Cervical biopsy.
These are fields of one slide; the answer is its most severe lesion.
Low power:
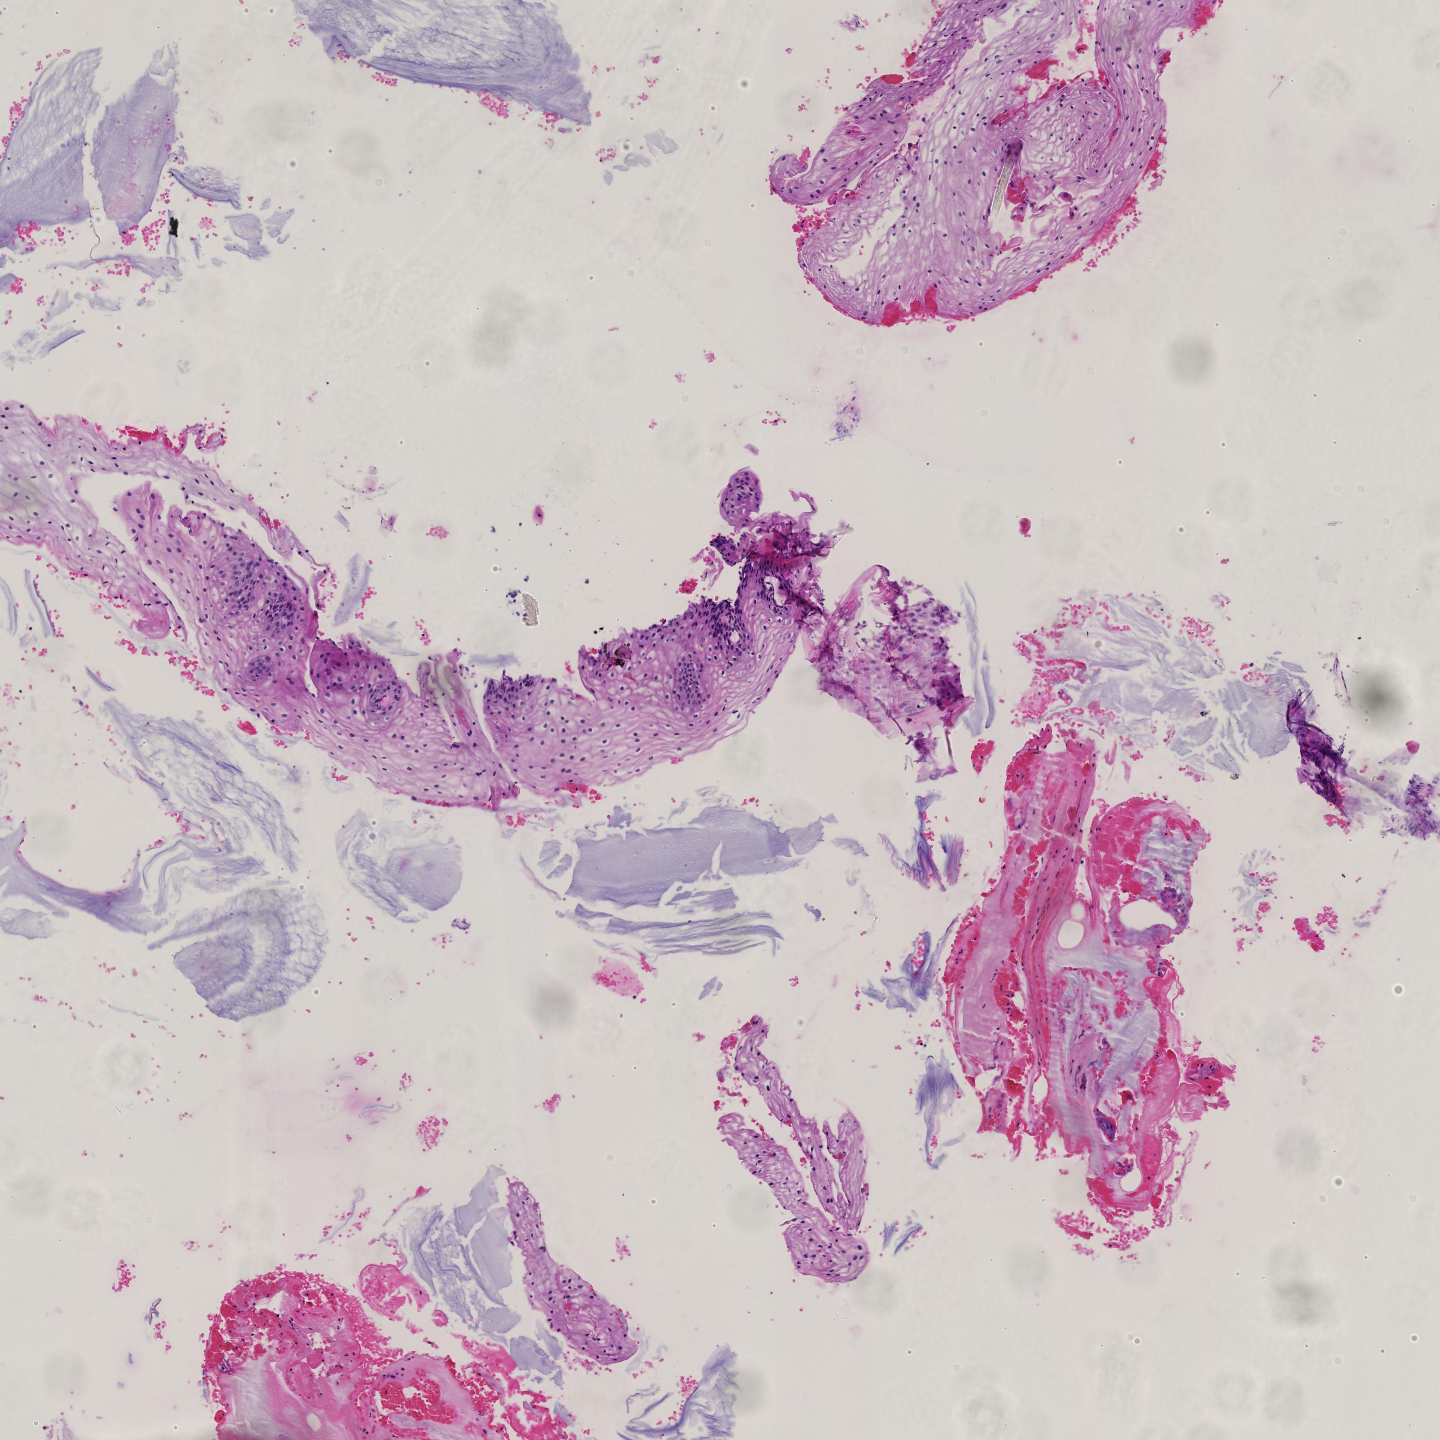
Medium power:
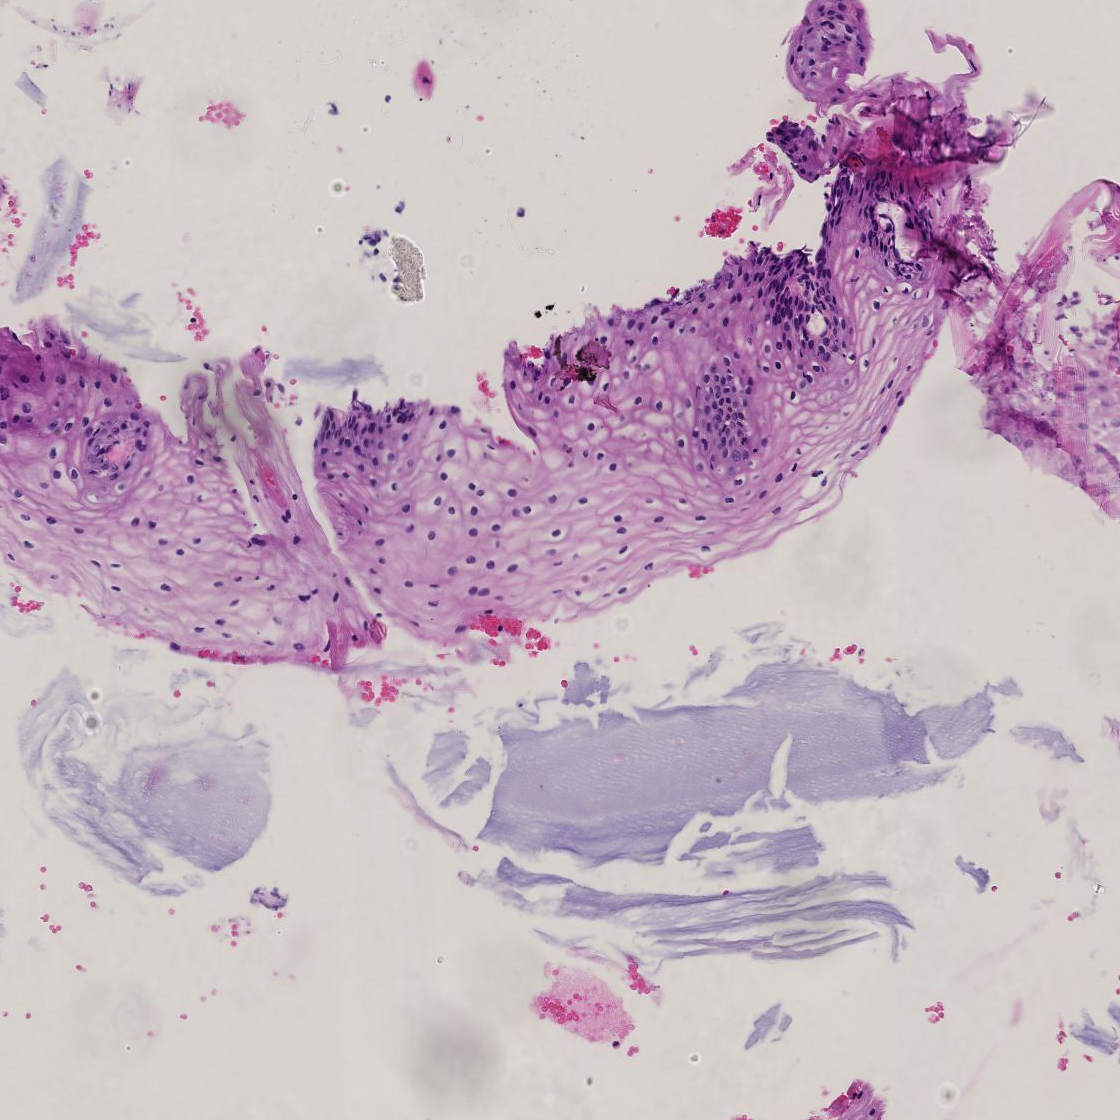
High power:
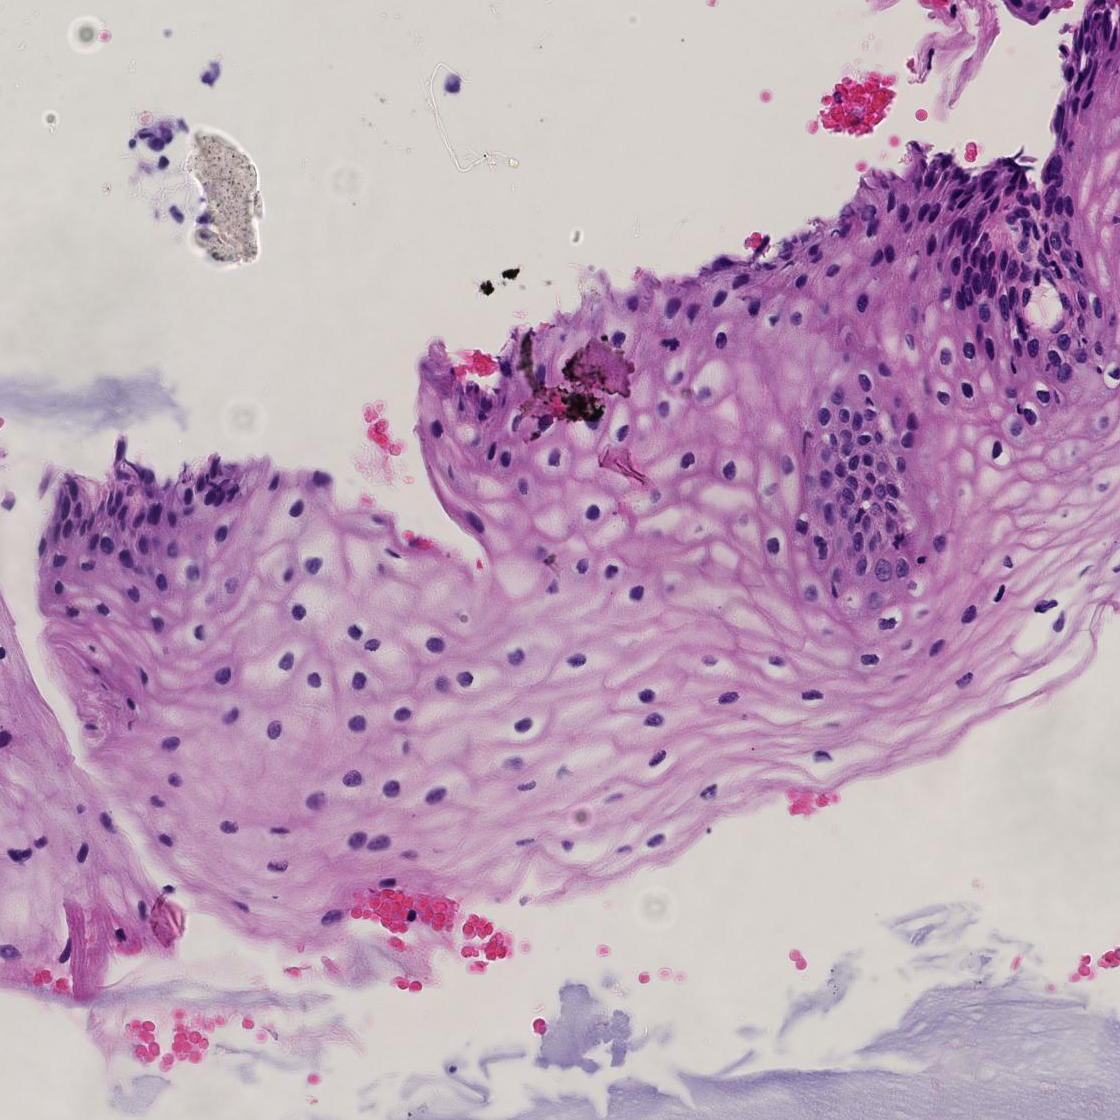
Slide grade: benign.